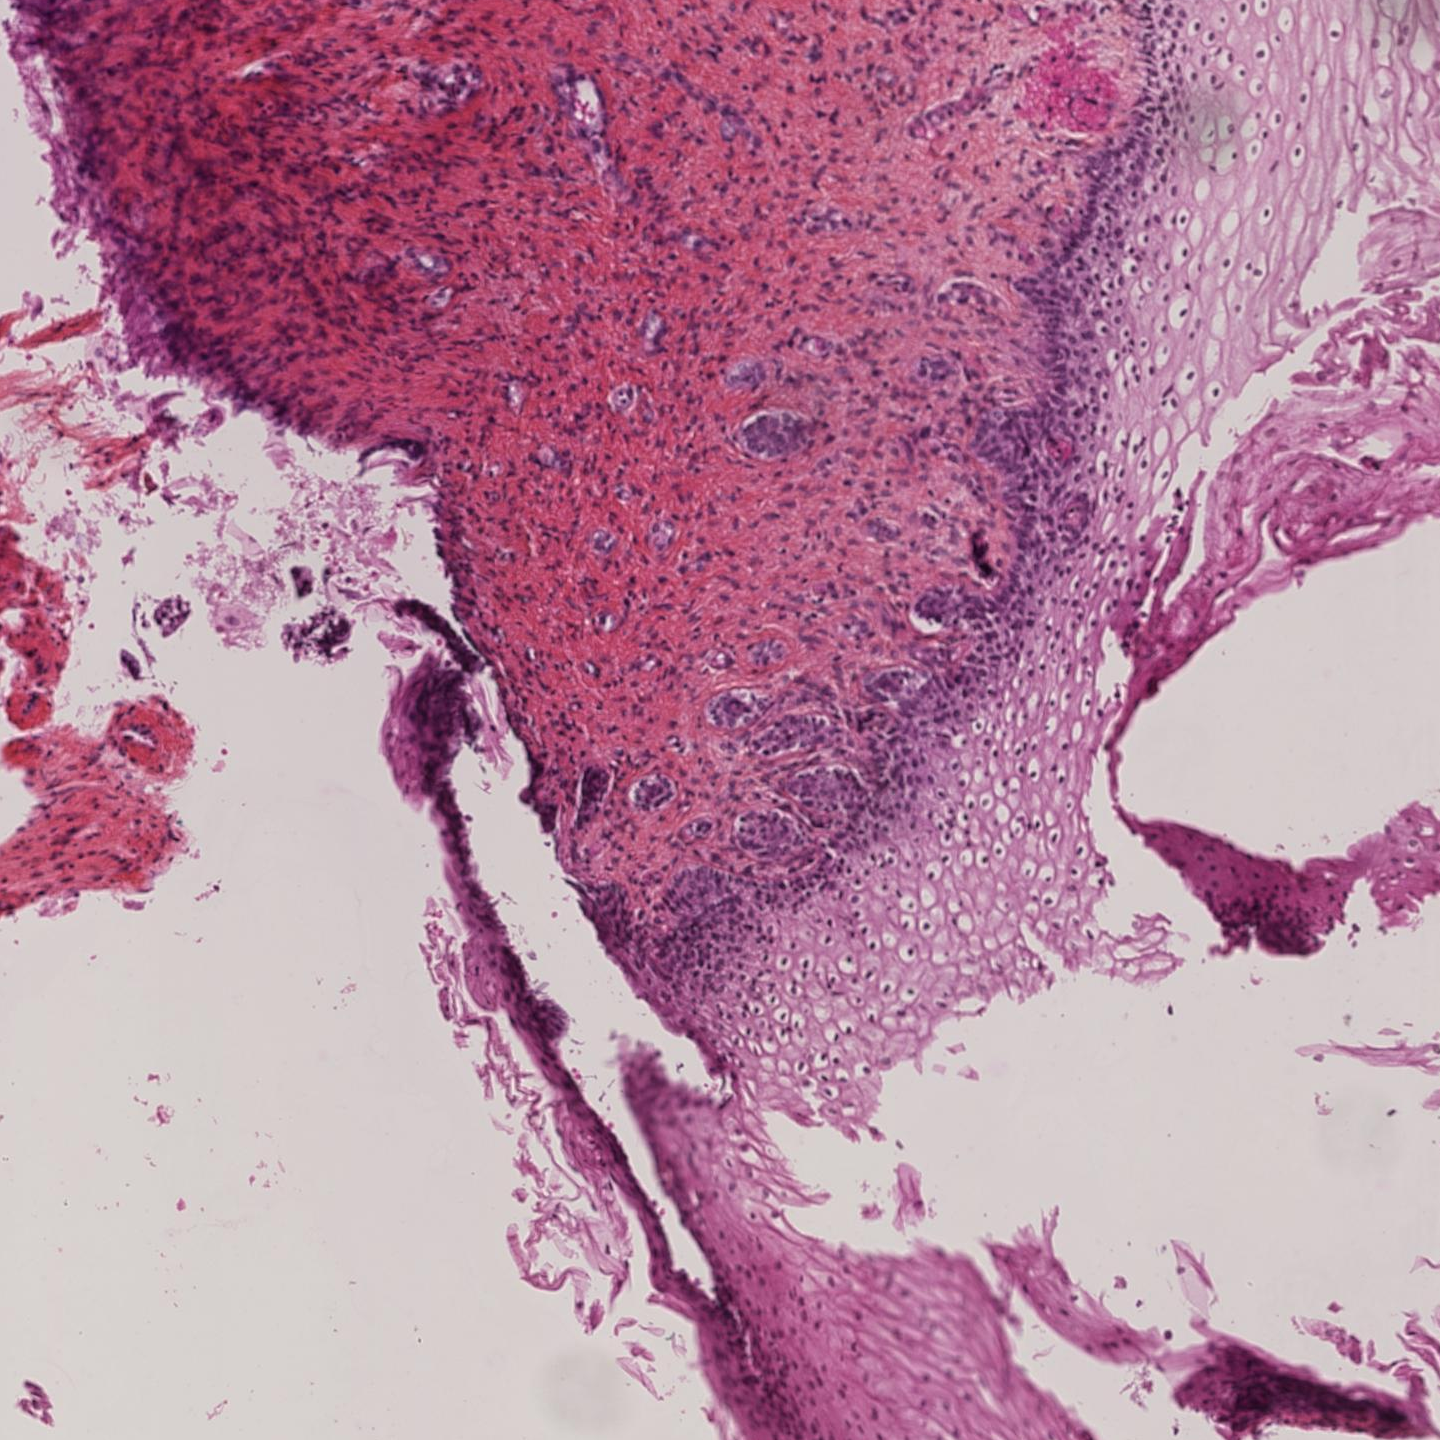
Biopsy of the uterine cervix.
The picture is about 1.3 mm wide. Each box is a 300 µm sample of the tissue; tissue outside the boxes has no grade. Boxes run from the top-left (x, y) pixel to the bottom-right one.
Benign: (623, 710) to (954, 1042)